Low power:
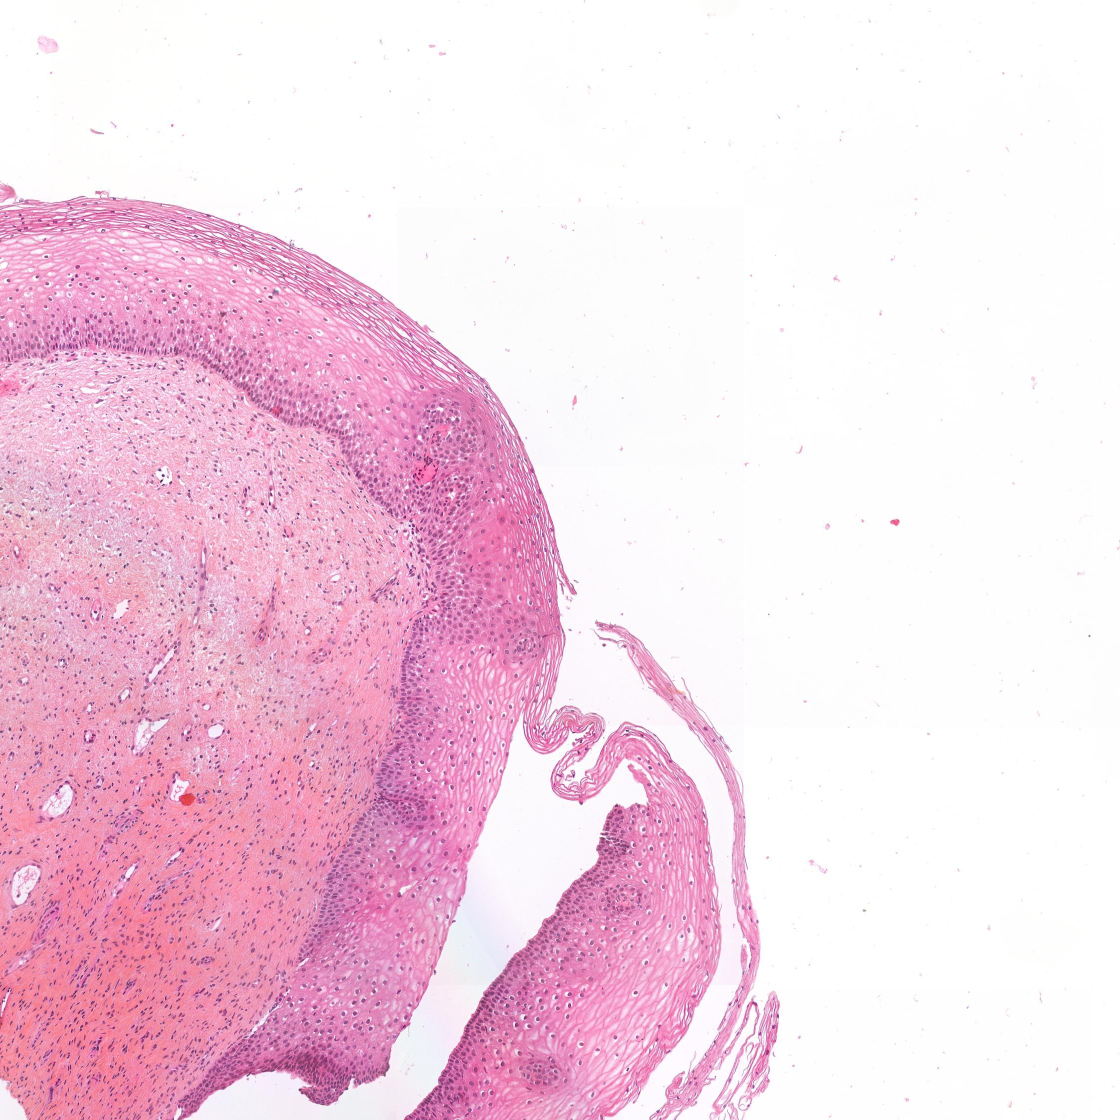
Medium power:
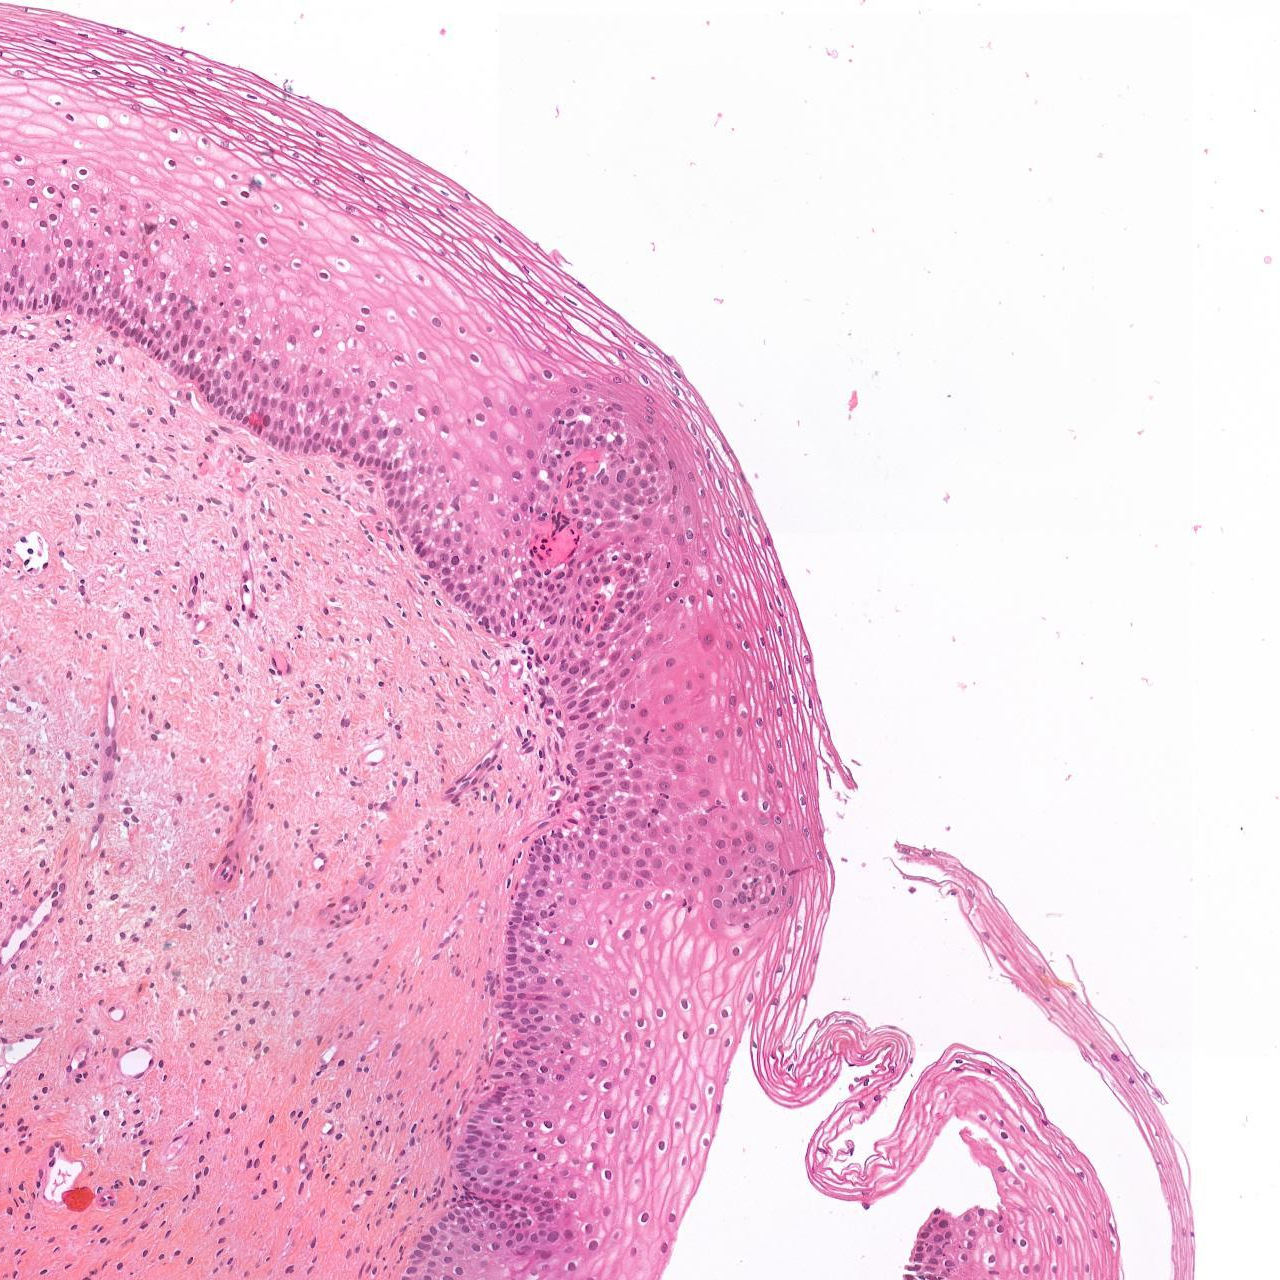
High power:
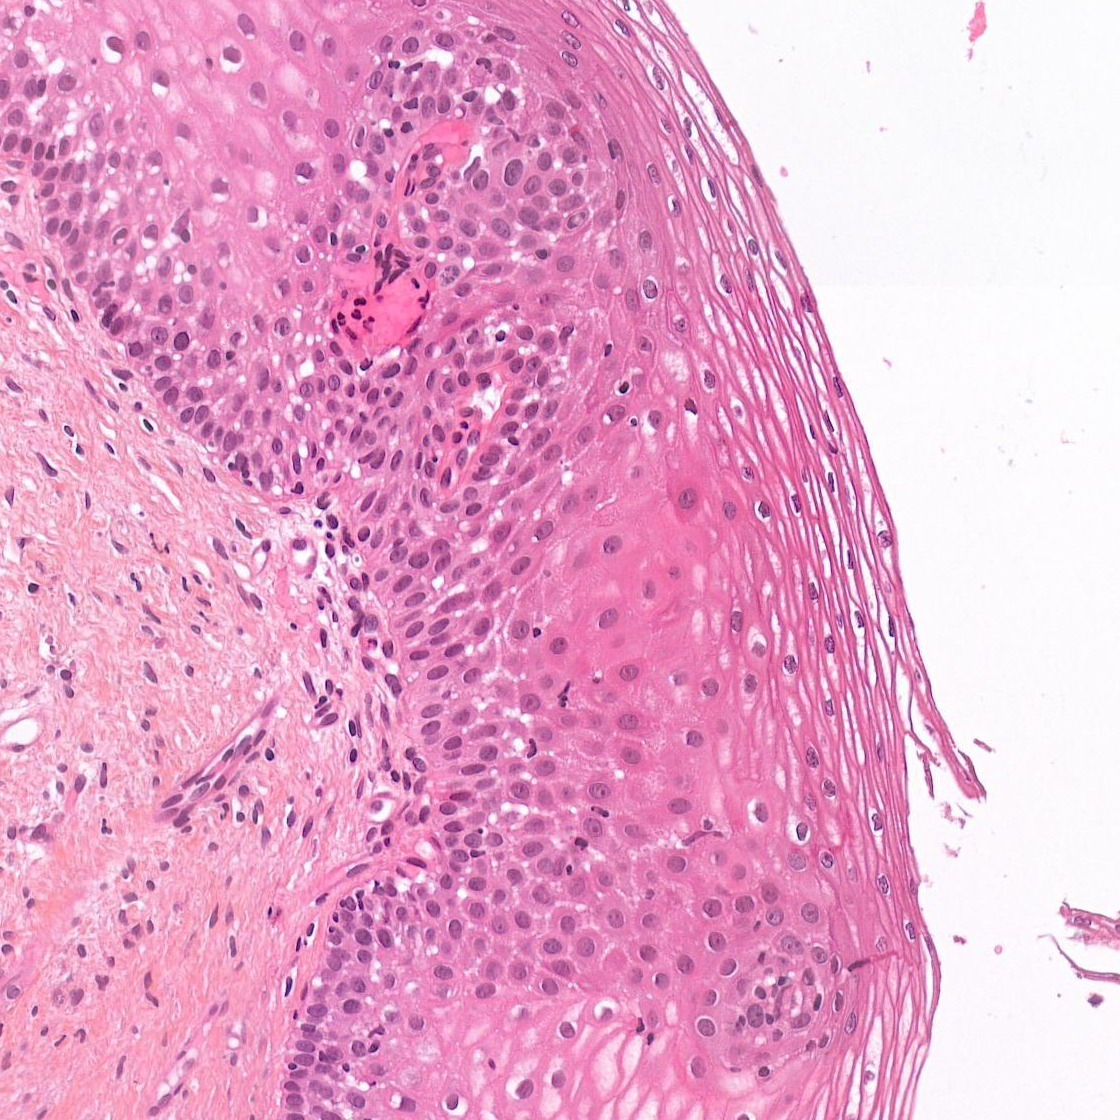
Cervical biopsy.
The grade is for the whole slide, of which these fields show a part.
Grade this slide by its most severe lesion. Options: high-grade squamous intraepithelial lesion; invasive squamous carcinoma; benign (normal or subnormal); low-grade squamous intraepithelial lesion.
Benign (normal or subnormal).